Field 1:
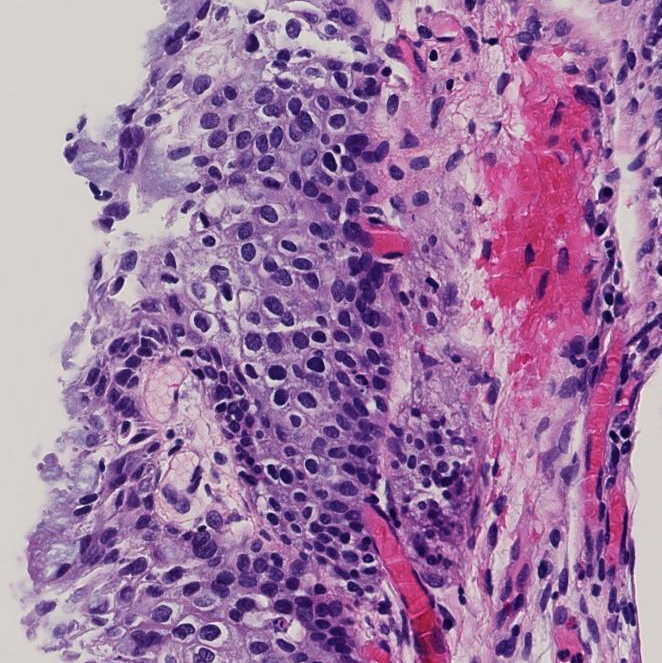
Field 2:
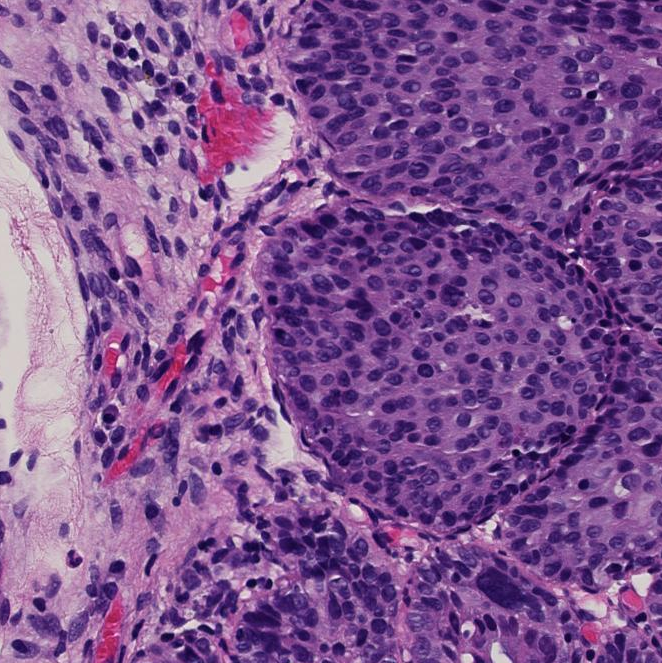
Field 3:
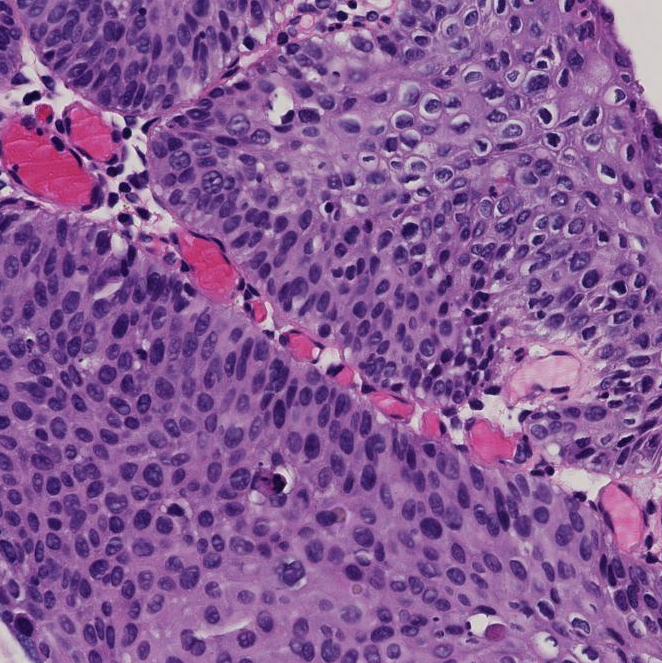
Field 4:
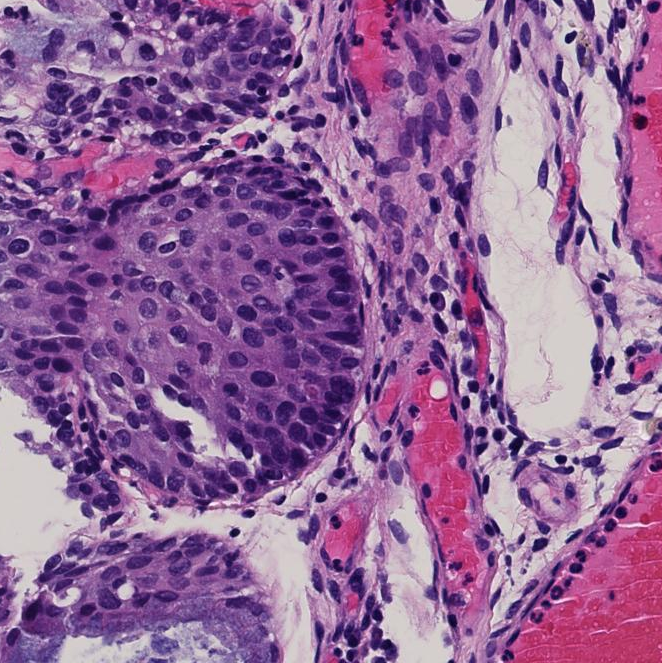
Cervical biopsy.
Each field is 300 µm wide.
Field 1: high-grade squamous intraepithelial lesion.
Field 2: high-grade squamous intraepithelial lesion.
Field 3: high-grade squamous intraepithelial lesion.
Field 4: high-grade squamous intraepithelial lesion.